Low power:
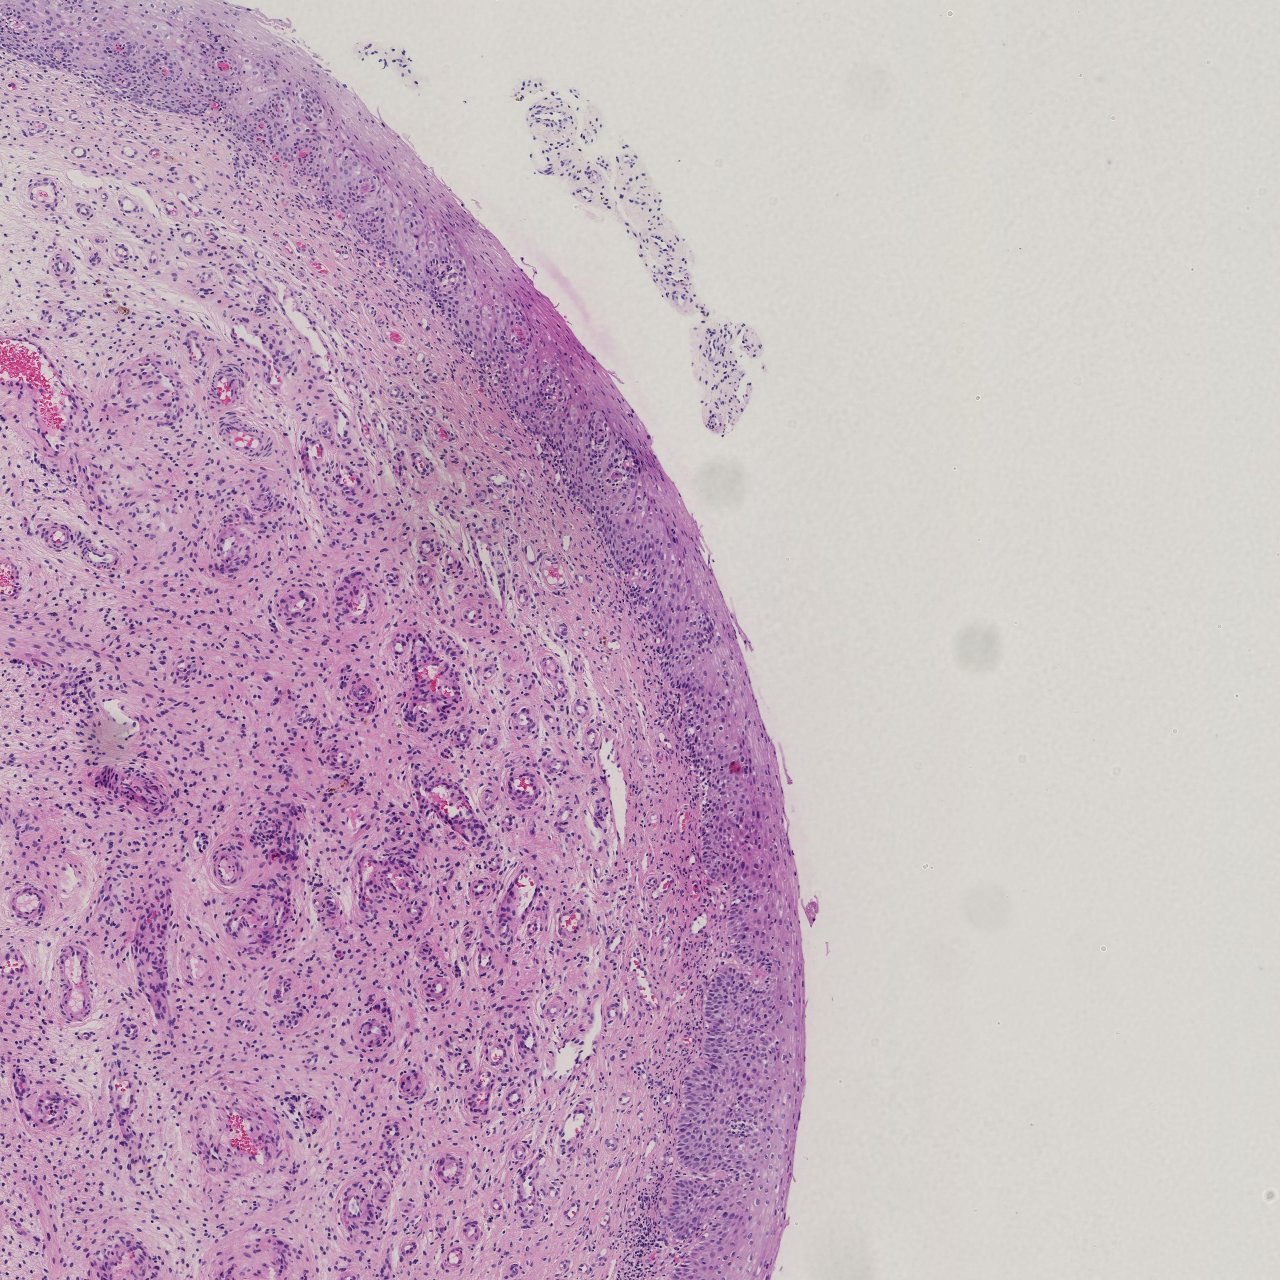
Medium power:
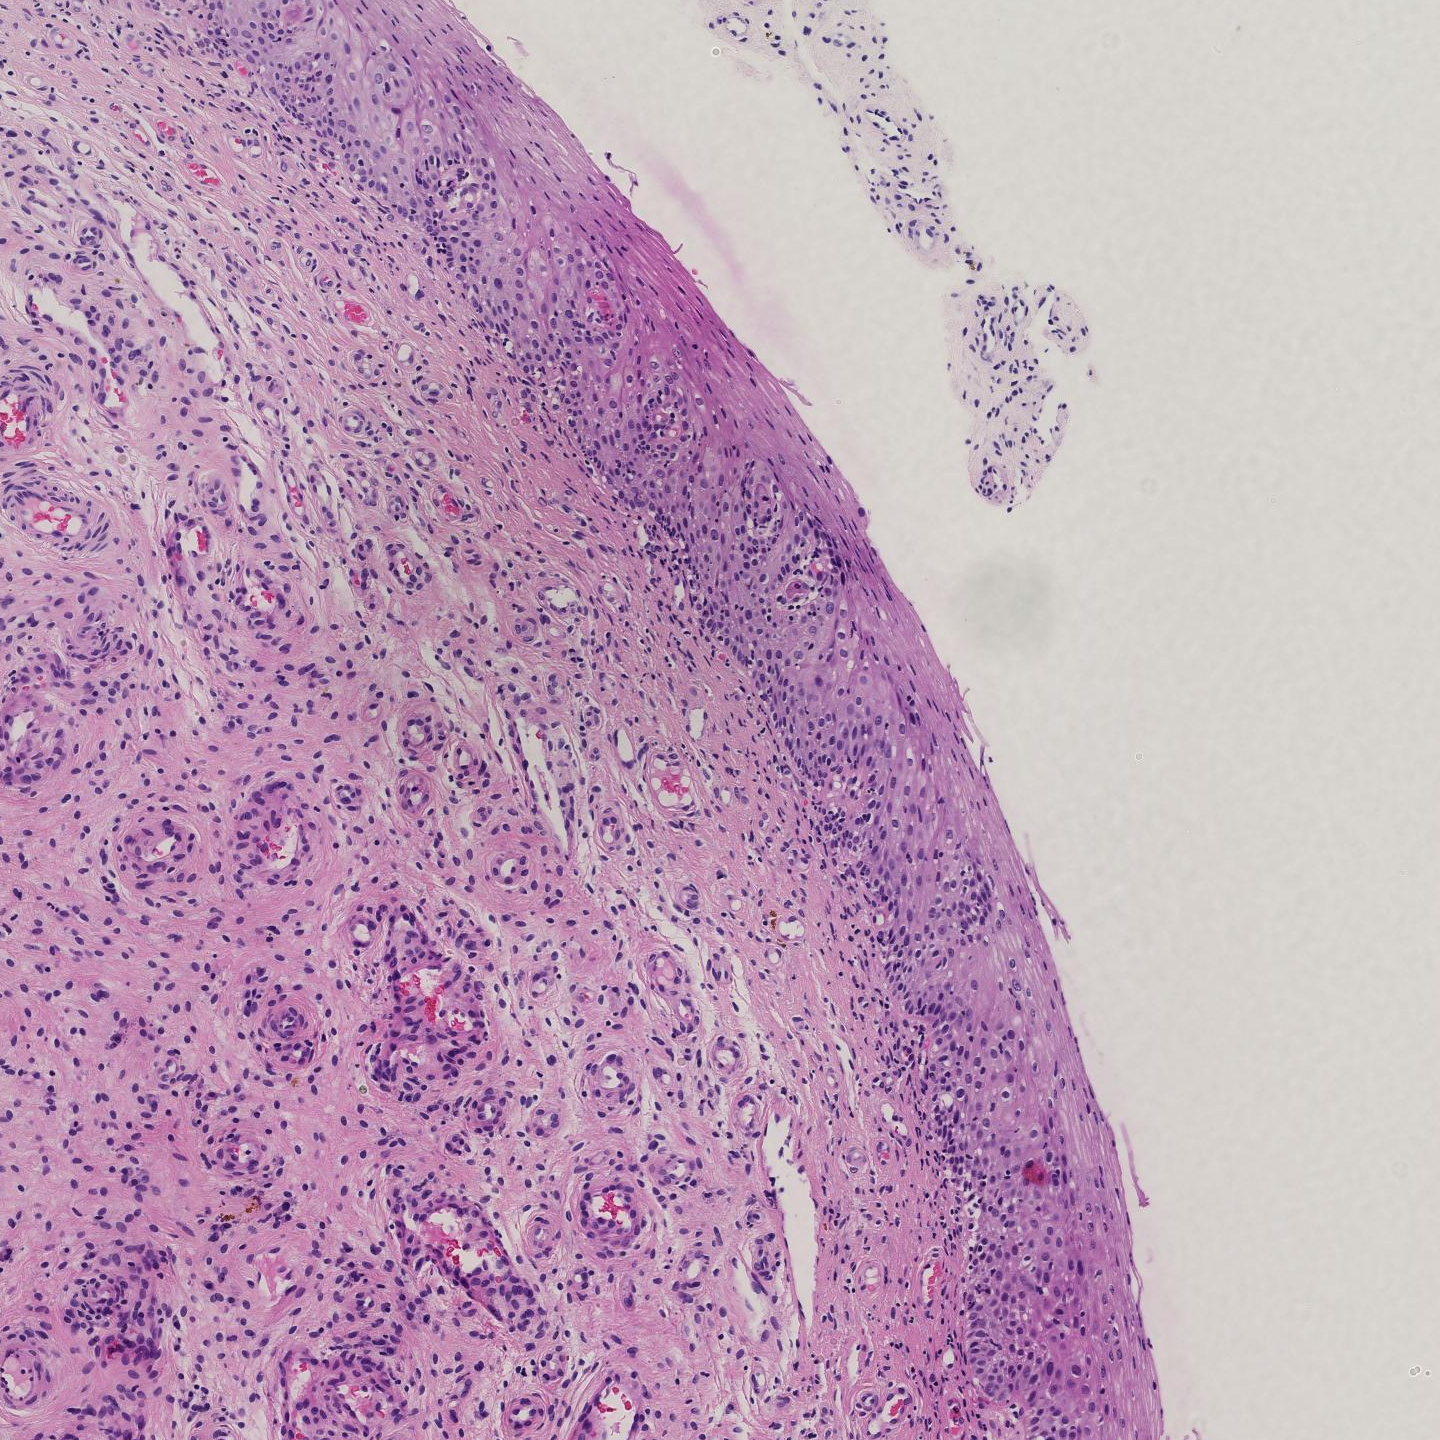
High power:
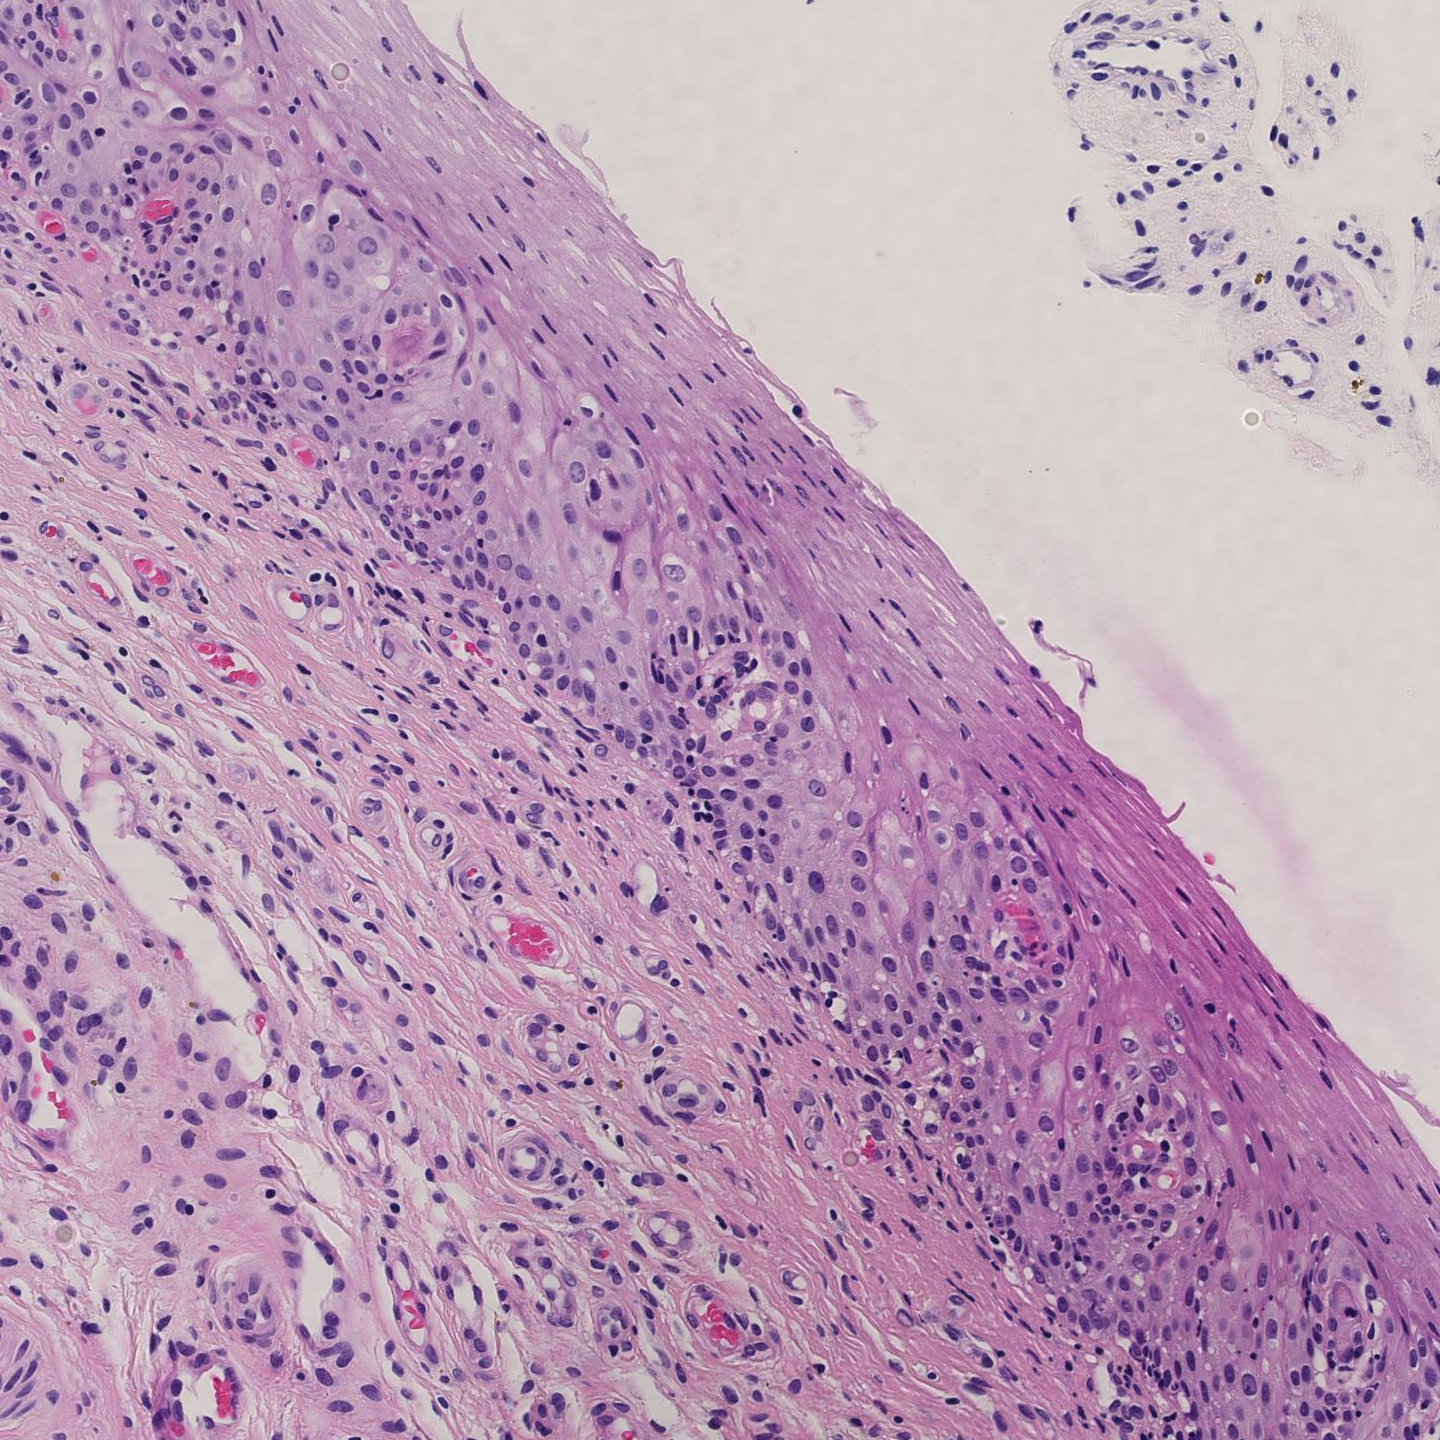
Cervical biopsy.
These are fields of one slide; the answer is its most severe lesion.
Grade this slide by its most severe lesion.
Slide grade: benign (normal or subnormal).